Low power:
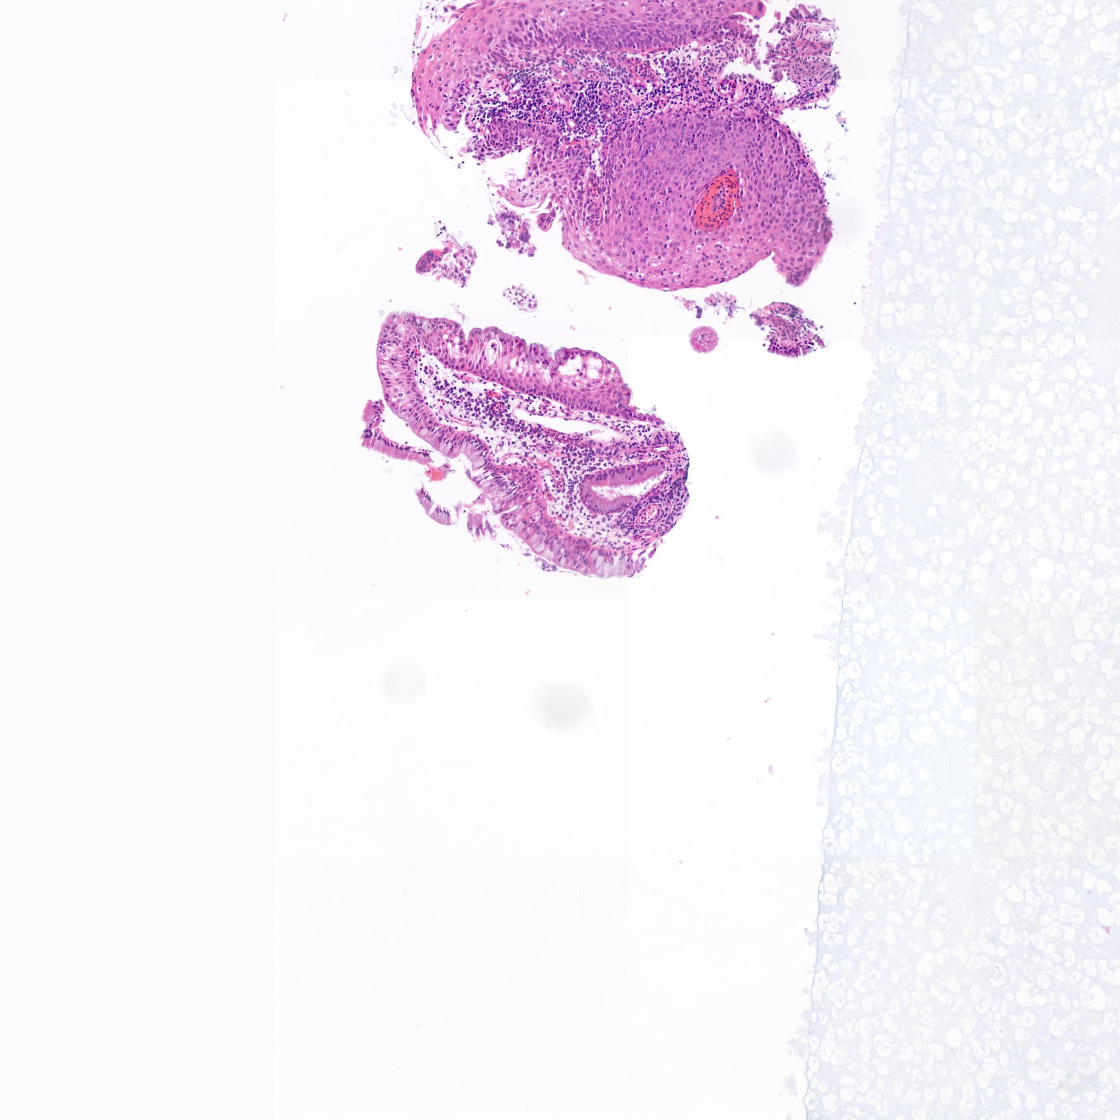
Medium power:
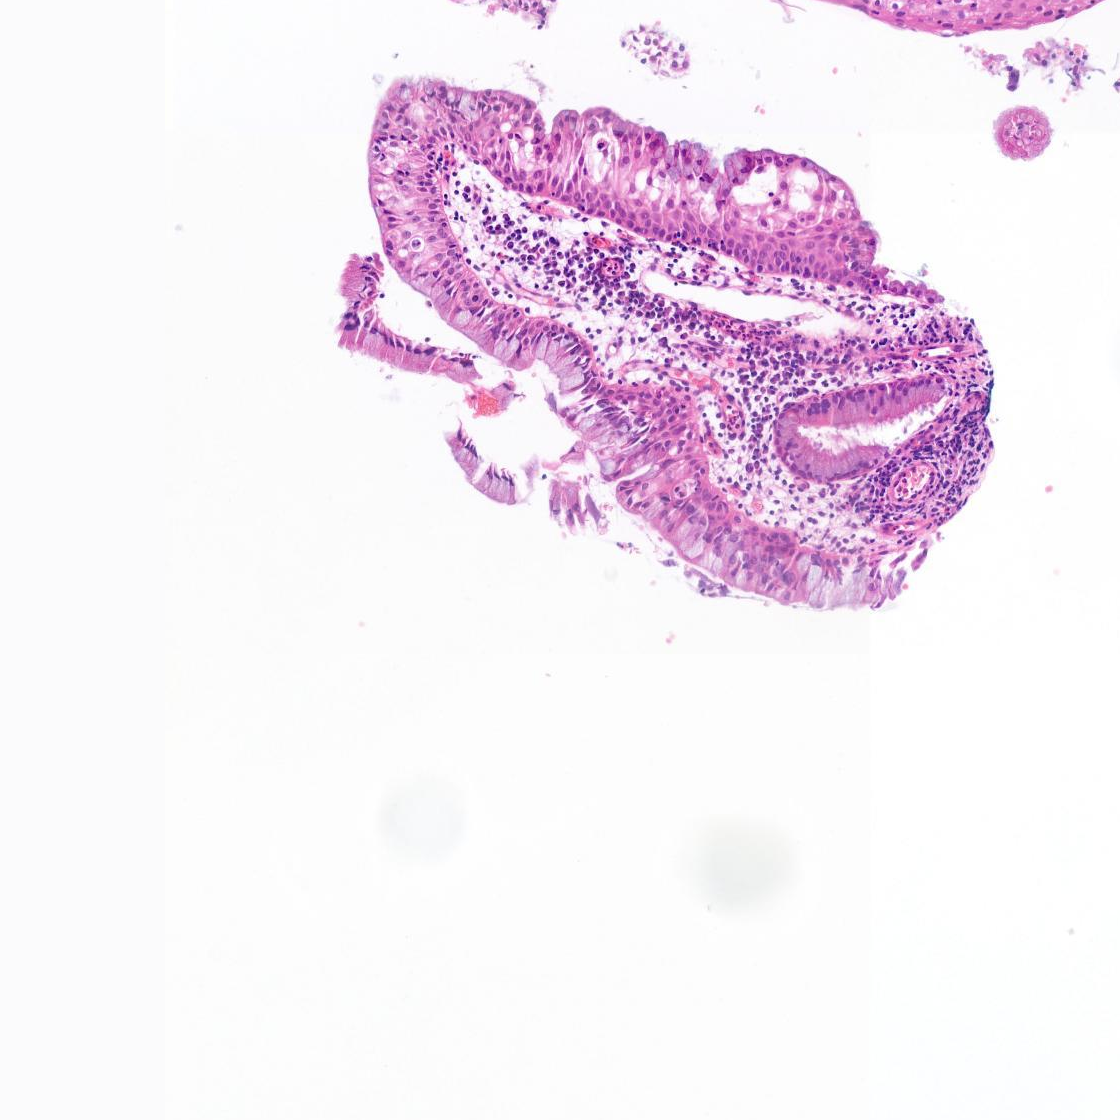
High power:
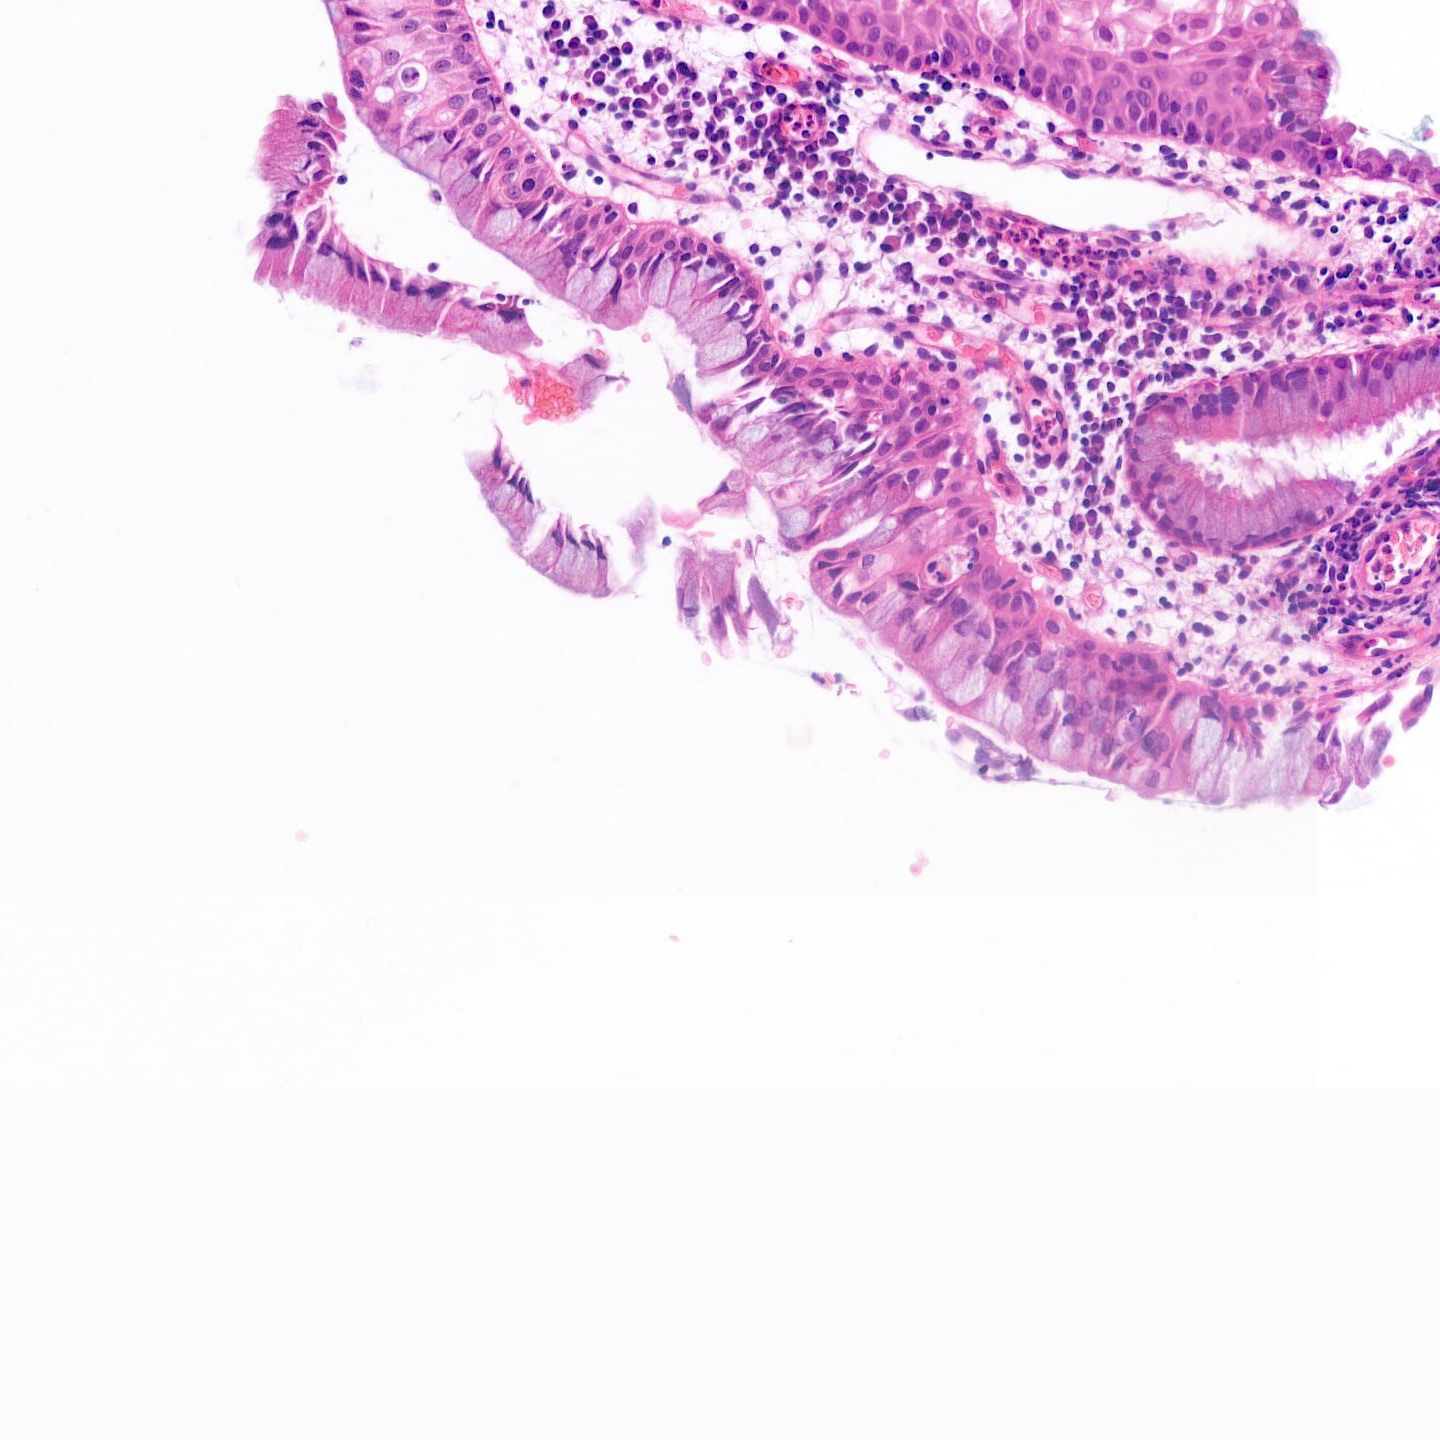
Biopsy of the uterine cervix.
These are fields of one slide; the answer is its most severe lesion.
Most severe finding on the slide: benign (normal or subnormal).